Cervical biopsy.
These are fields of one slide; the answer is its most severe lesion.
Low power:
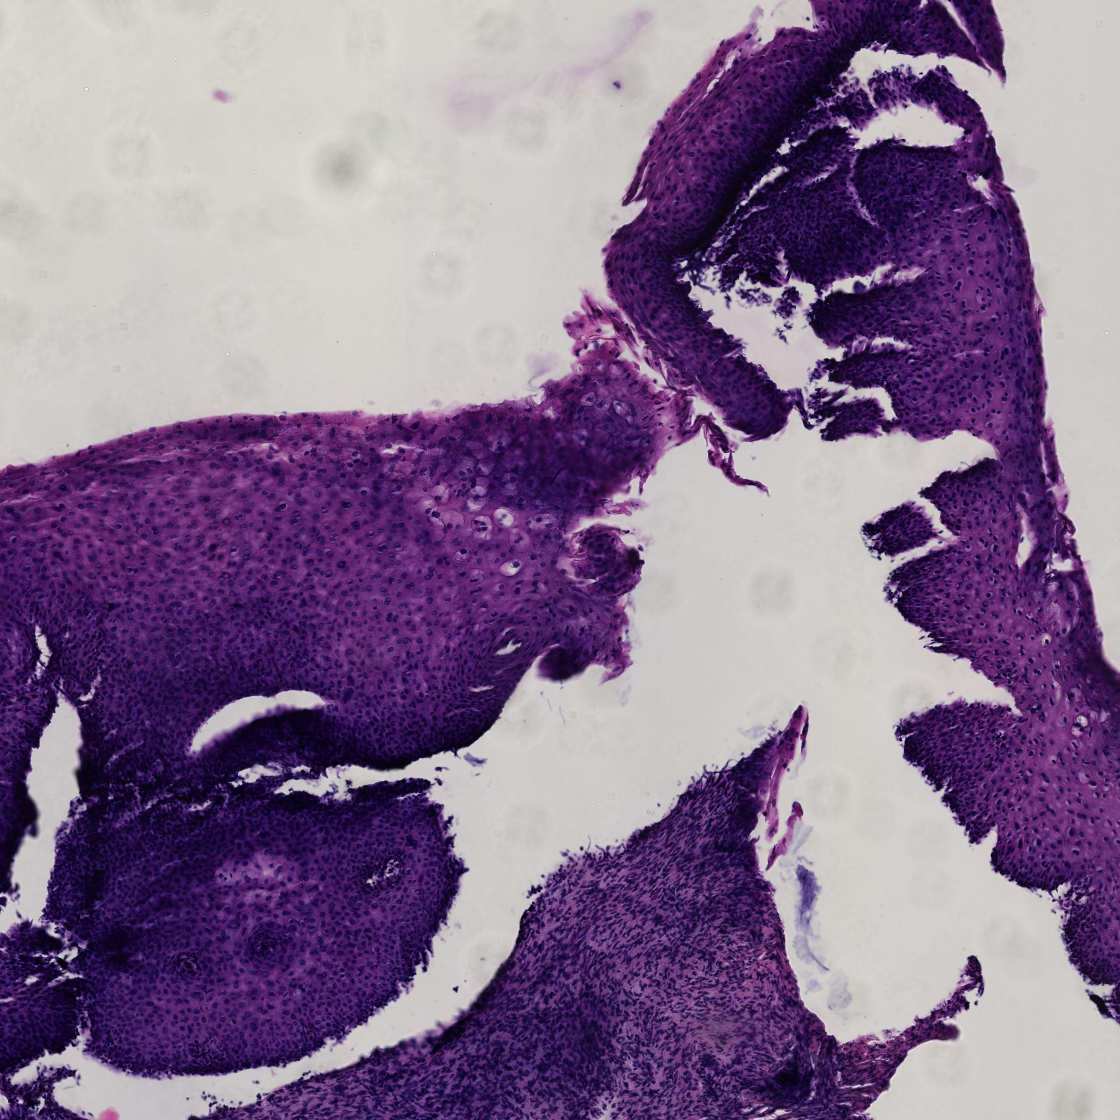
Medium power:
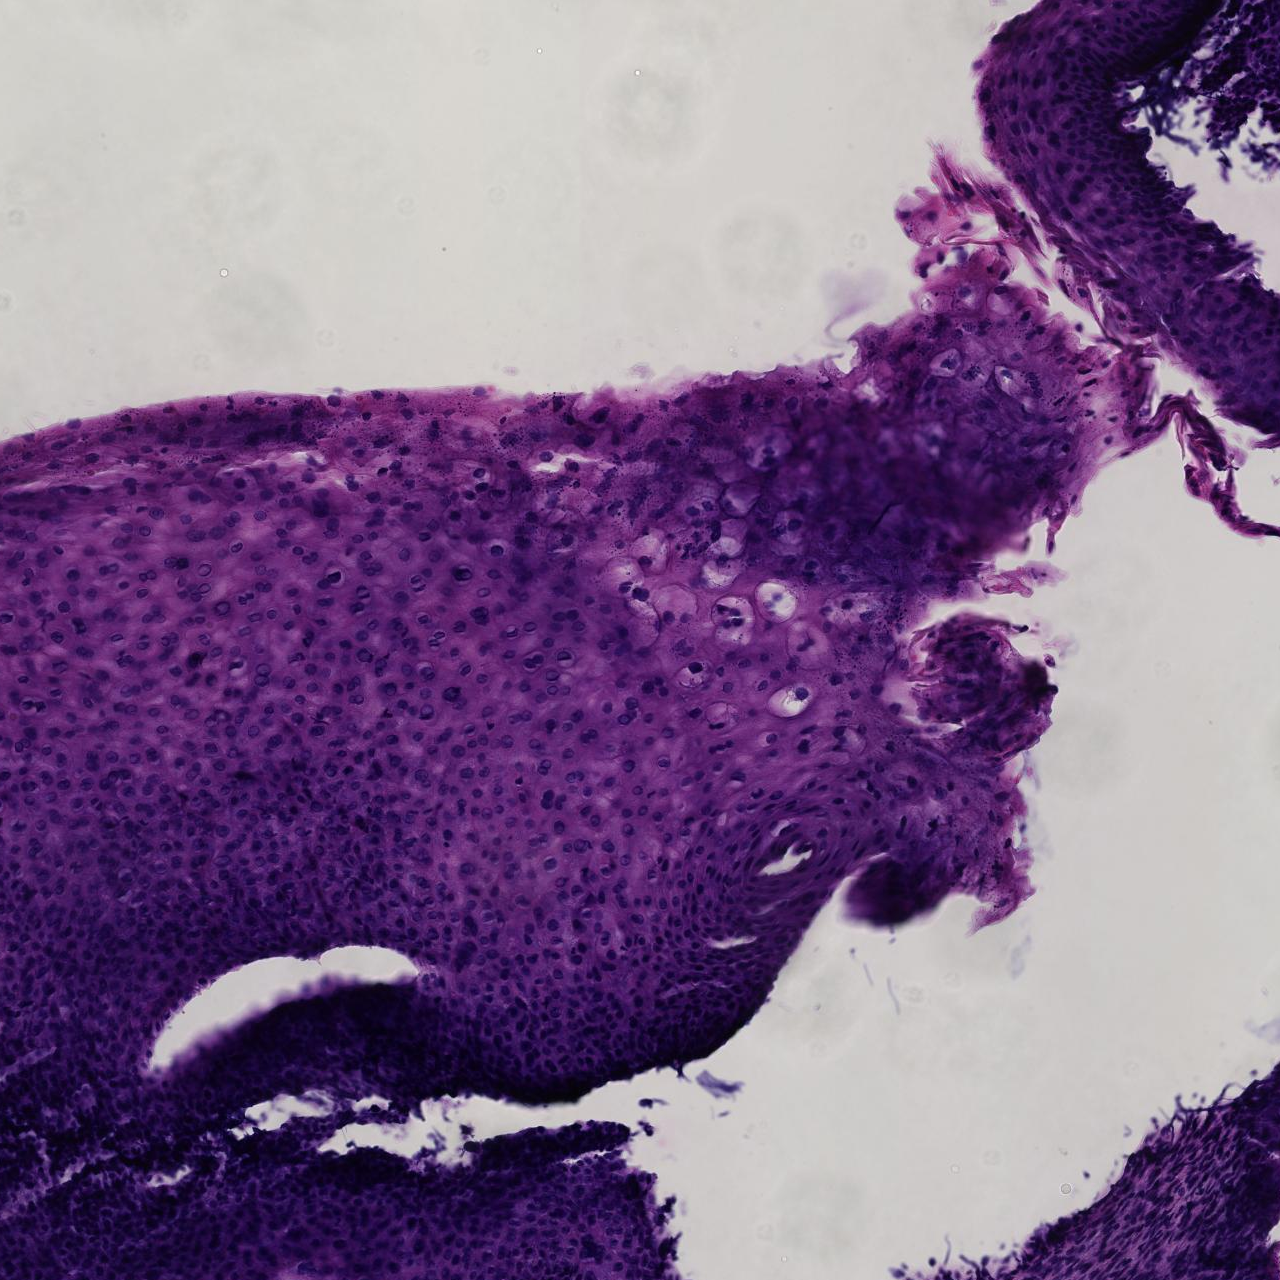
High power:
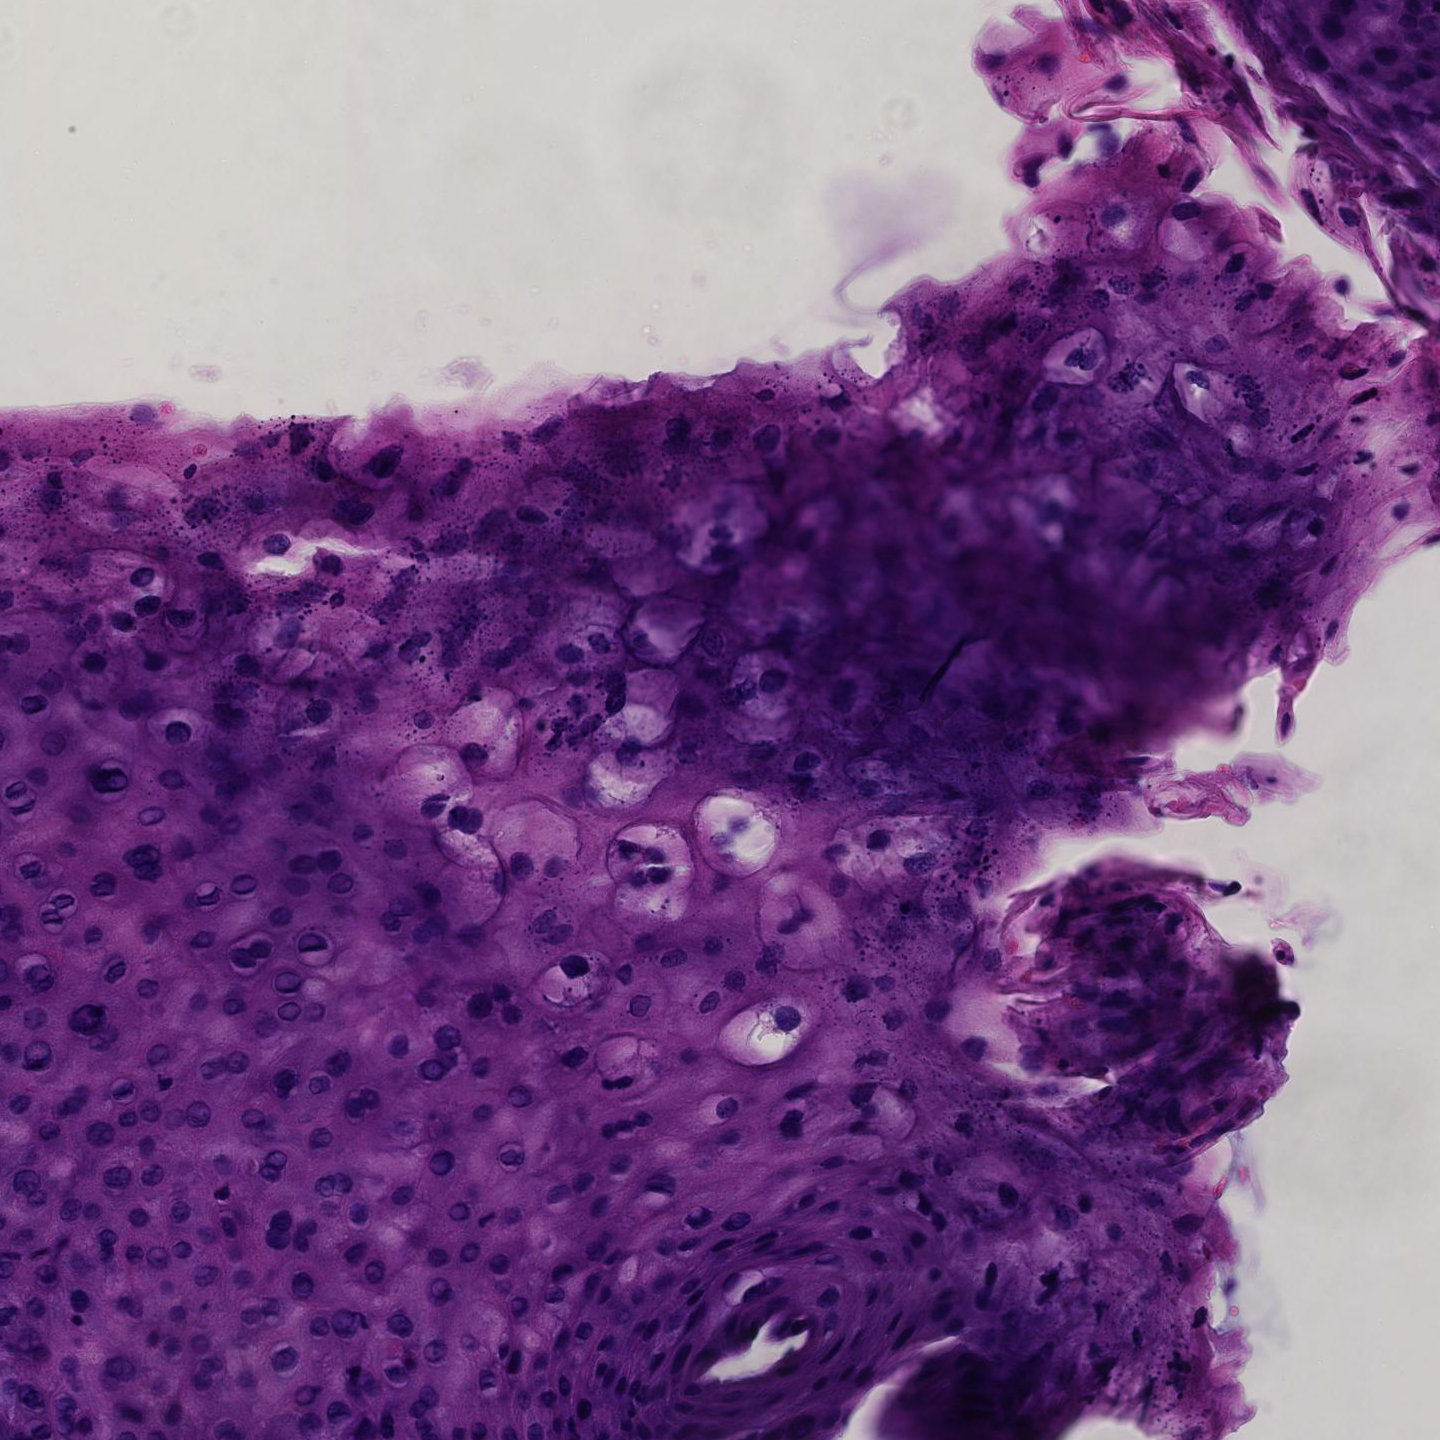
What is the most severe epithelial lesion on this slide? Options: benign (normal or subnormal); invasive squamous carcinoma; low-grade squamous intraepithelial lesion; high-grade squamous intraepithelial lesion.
Low-grade squamous intraepithelial lesion.